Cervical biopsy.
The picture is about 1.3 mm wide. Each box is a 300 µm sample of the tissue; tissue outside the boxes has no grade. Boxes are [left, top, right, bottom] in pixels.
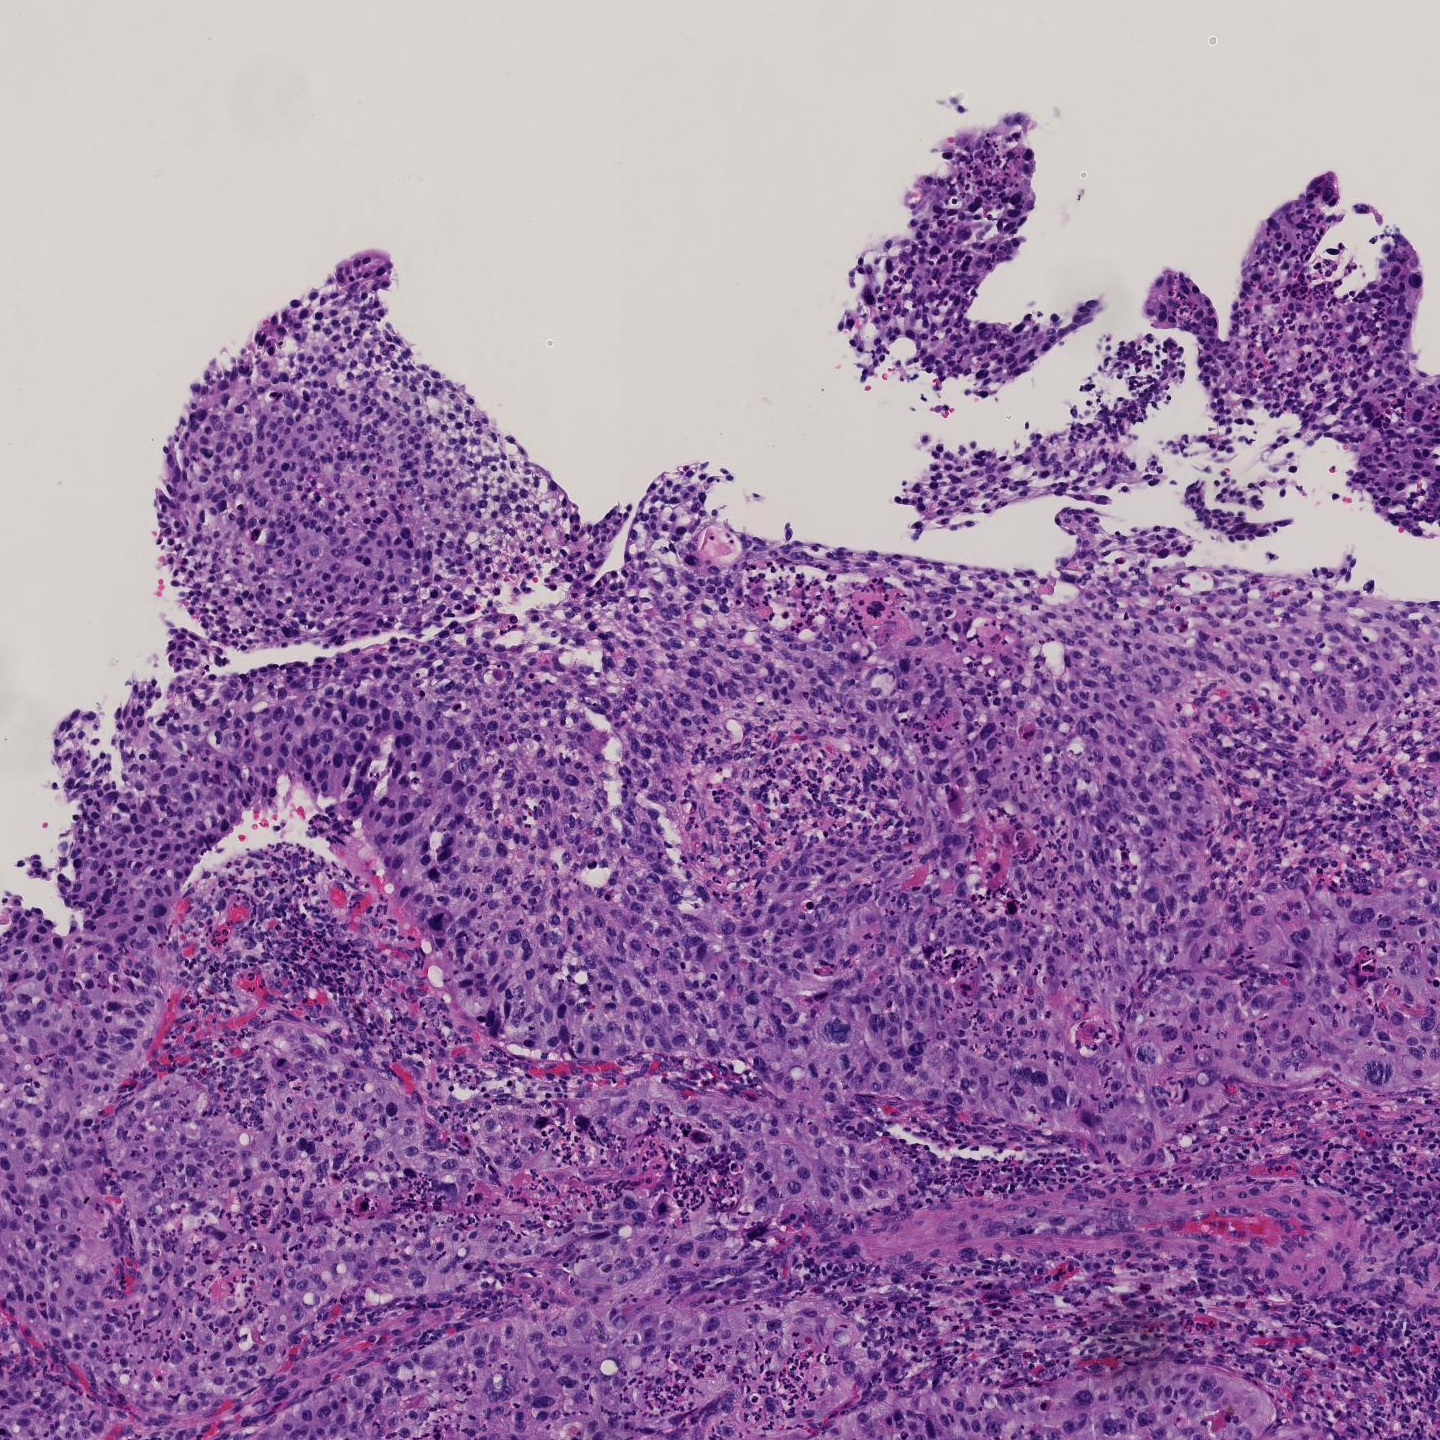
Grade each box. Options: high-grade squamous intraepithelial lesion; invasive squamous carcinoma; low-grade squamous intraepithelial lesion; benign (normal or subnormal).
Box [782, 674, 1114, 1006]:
Invasive squamous carcinoma.